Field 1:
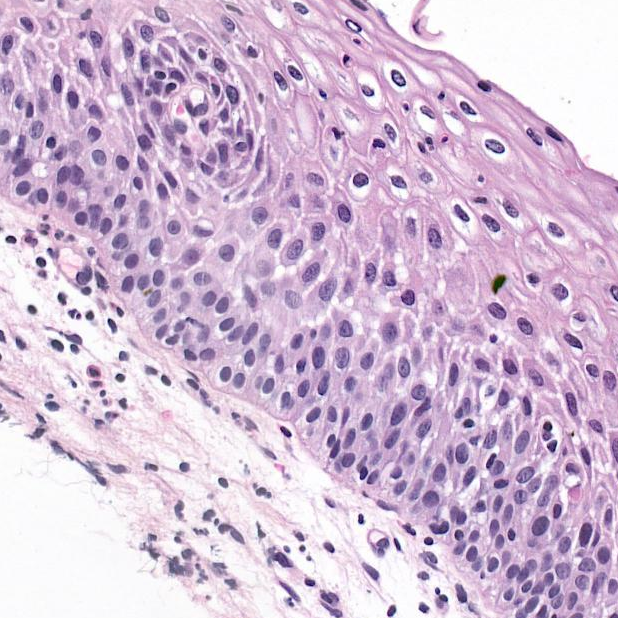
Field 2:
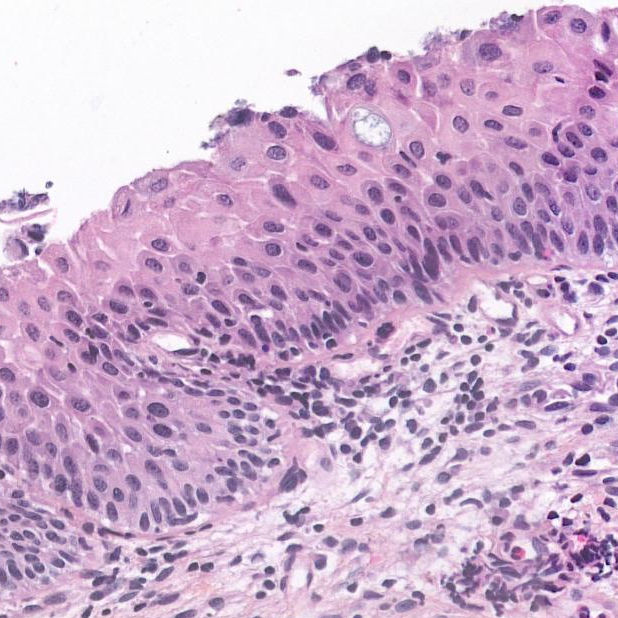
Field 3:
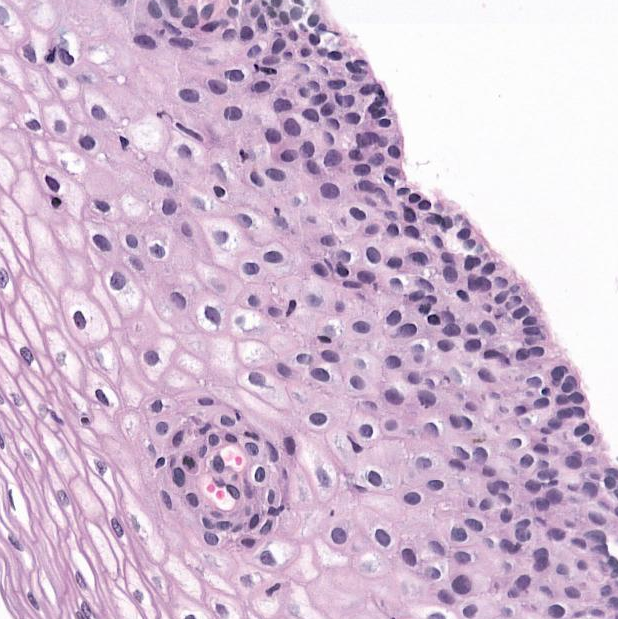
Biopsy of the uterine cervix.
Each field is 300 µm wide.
Field 1: benign (normal or subnormal).
Field 2: benign (normal or subnormal).
Field 3: benign (normal or subnormal).